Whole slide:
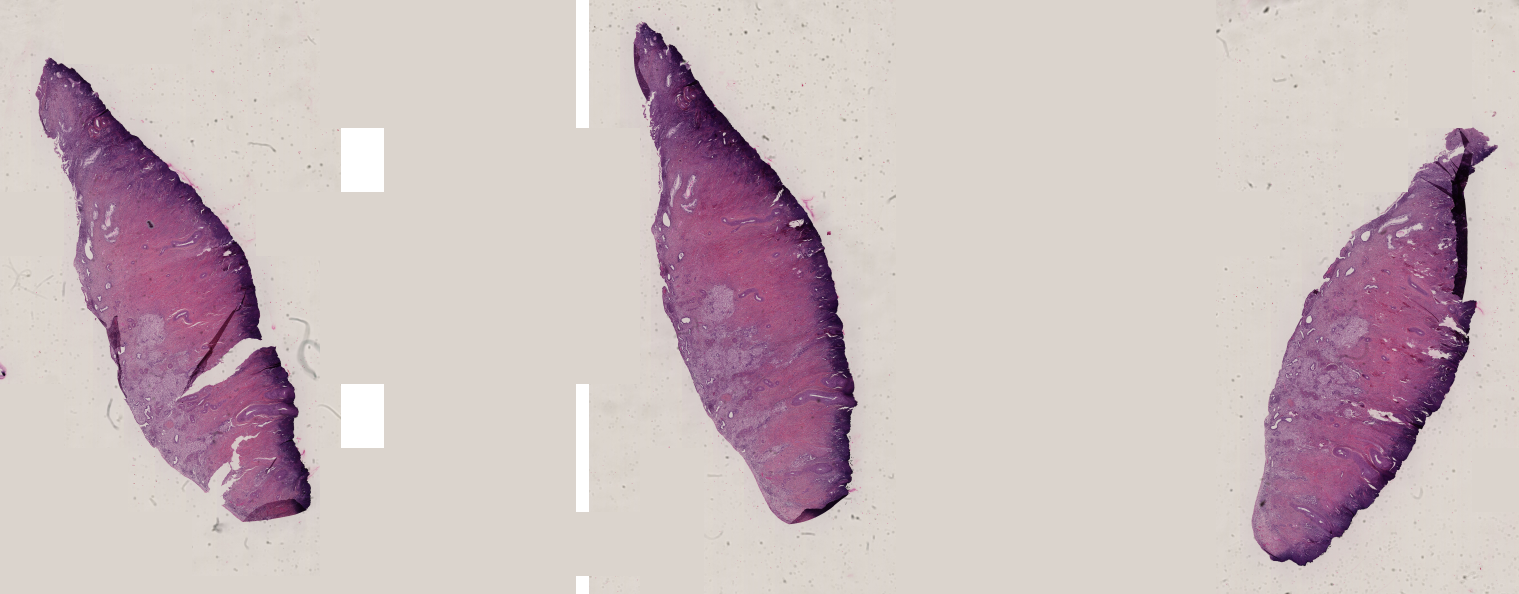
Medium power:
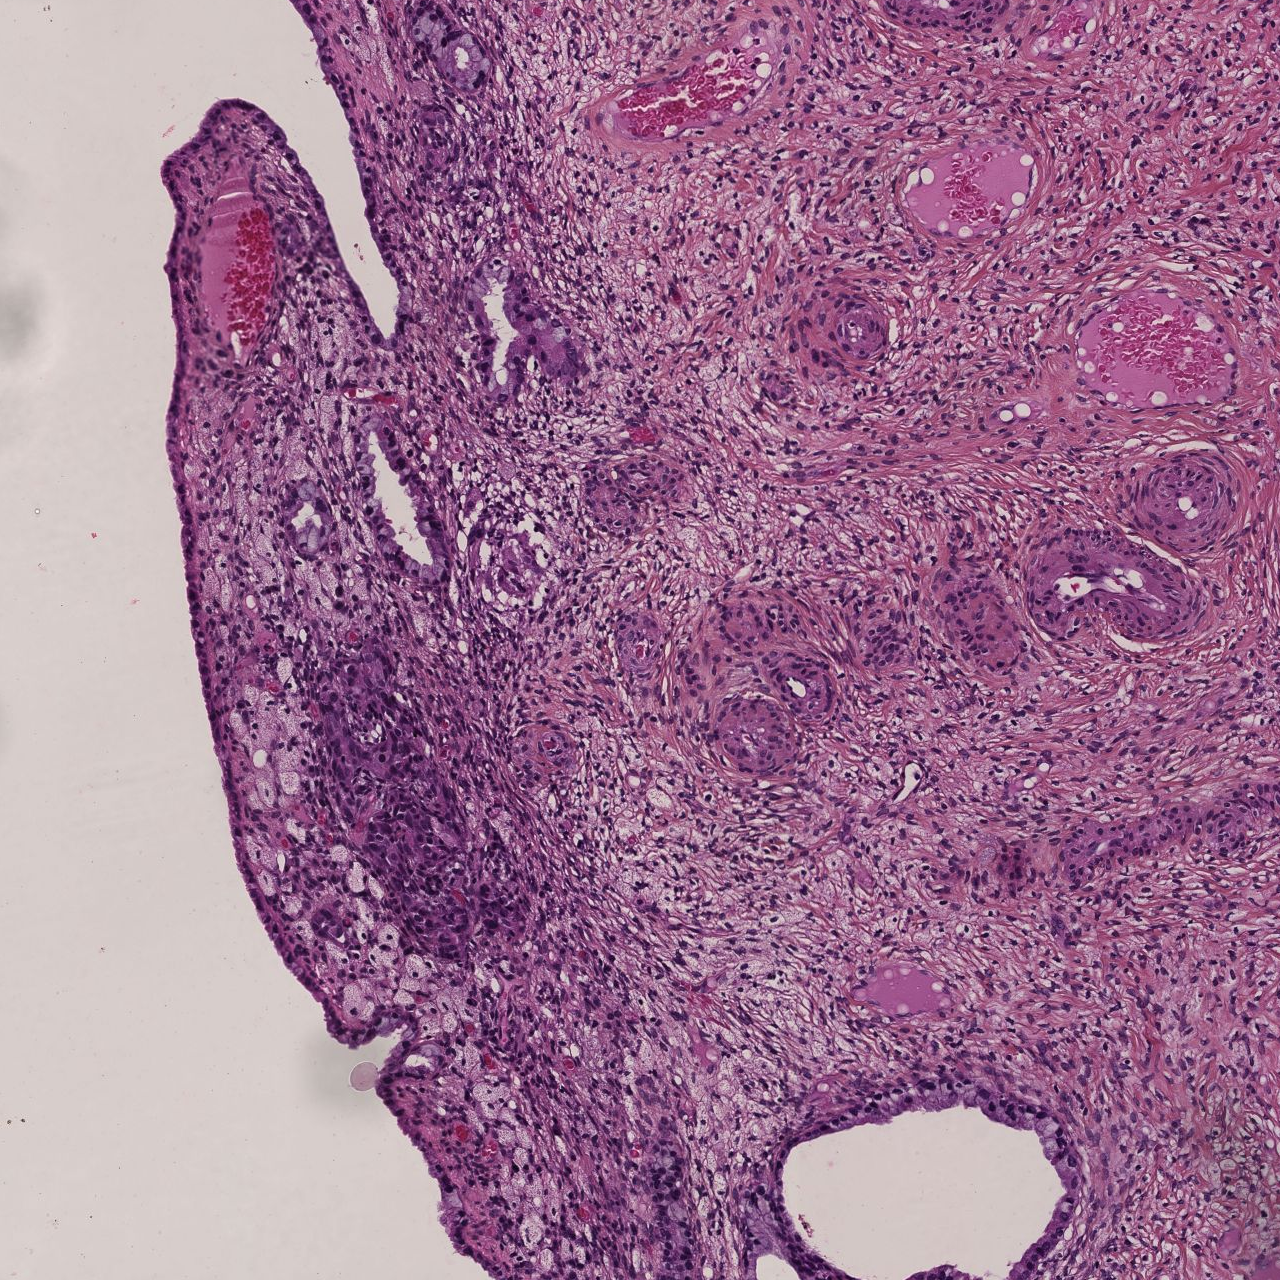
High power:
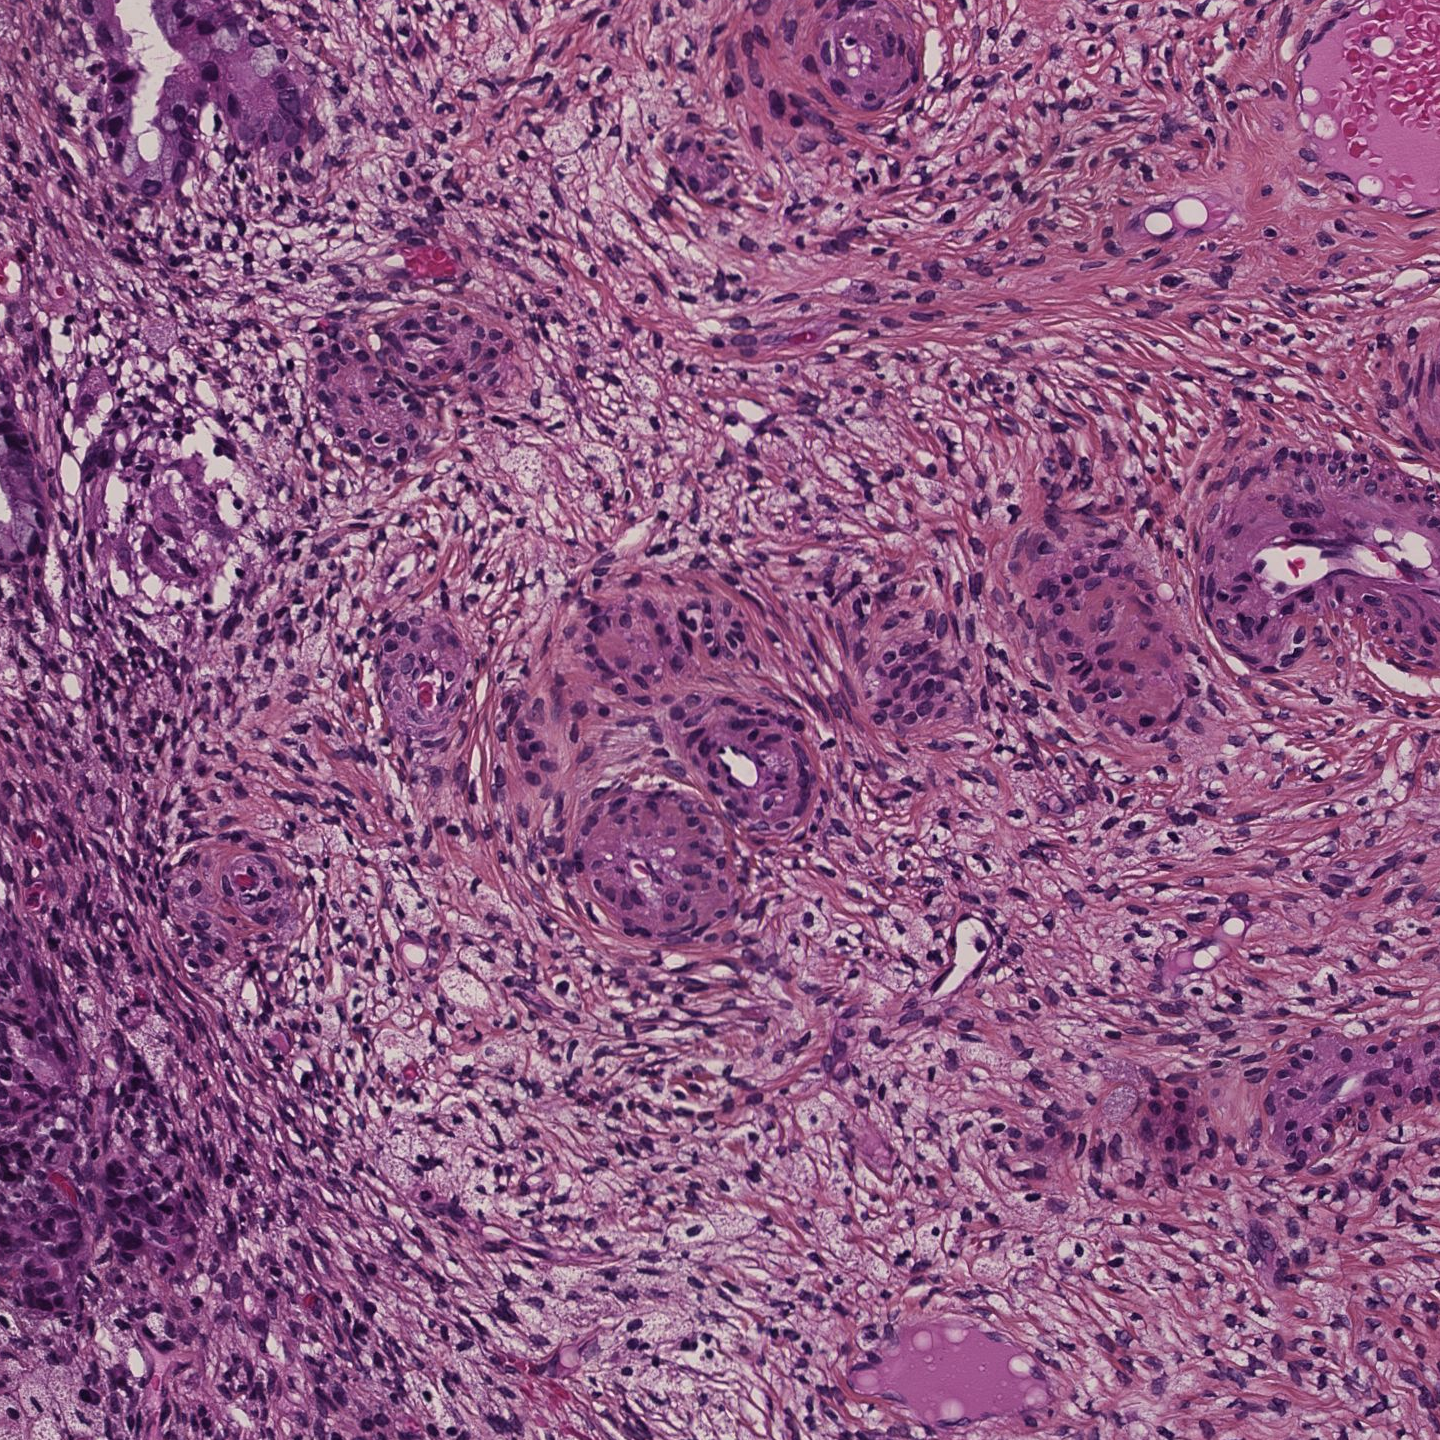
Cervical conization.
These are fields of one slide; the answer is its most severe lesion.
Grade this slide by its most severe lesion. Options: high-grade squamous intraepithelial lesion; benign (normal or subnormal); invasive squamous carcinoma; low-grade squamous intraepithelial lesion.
Invasive squamous carcinoma.